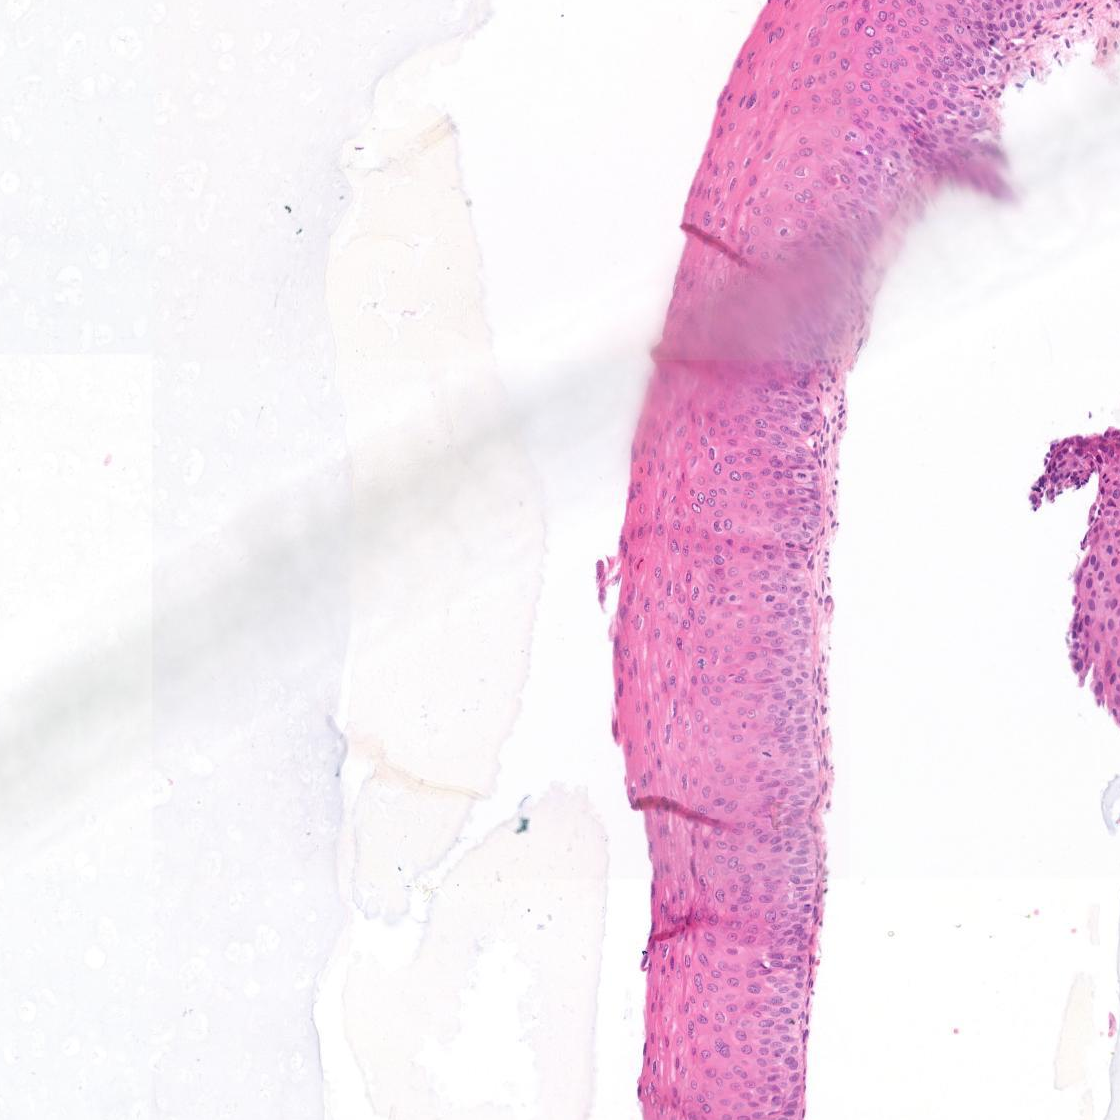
Biopsy of the uterine cervix.
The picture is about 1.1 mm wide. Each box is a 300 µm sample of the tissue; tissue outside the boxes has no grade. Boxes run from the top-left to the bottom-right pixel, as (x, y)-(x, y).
Low-grade squamous intraepithelial lesion: (568, 510)-(877, 820)